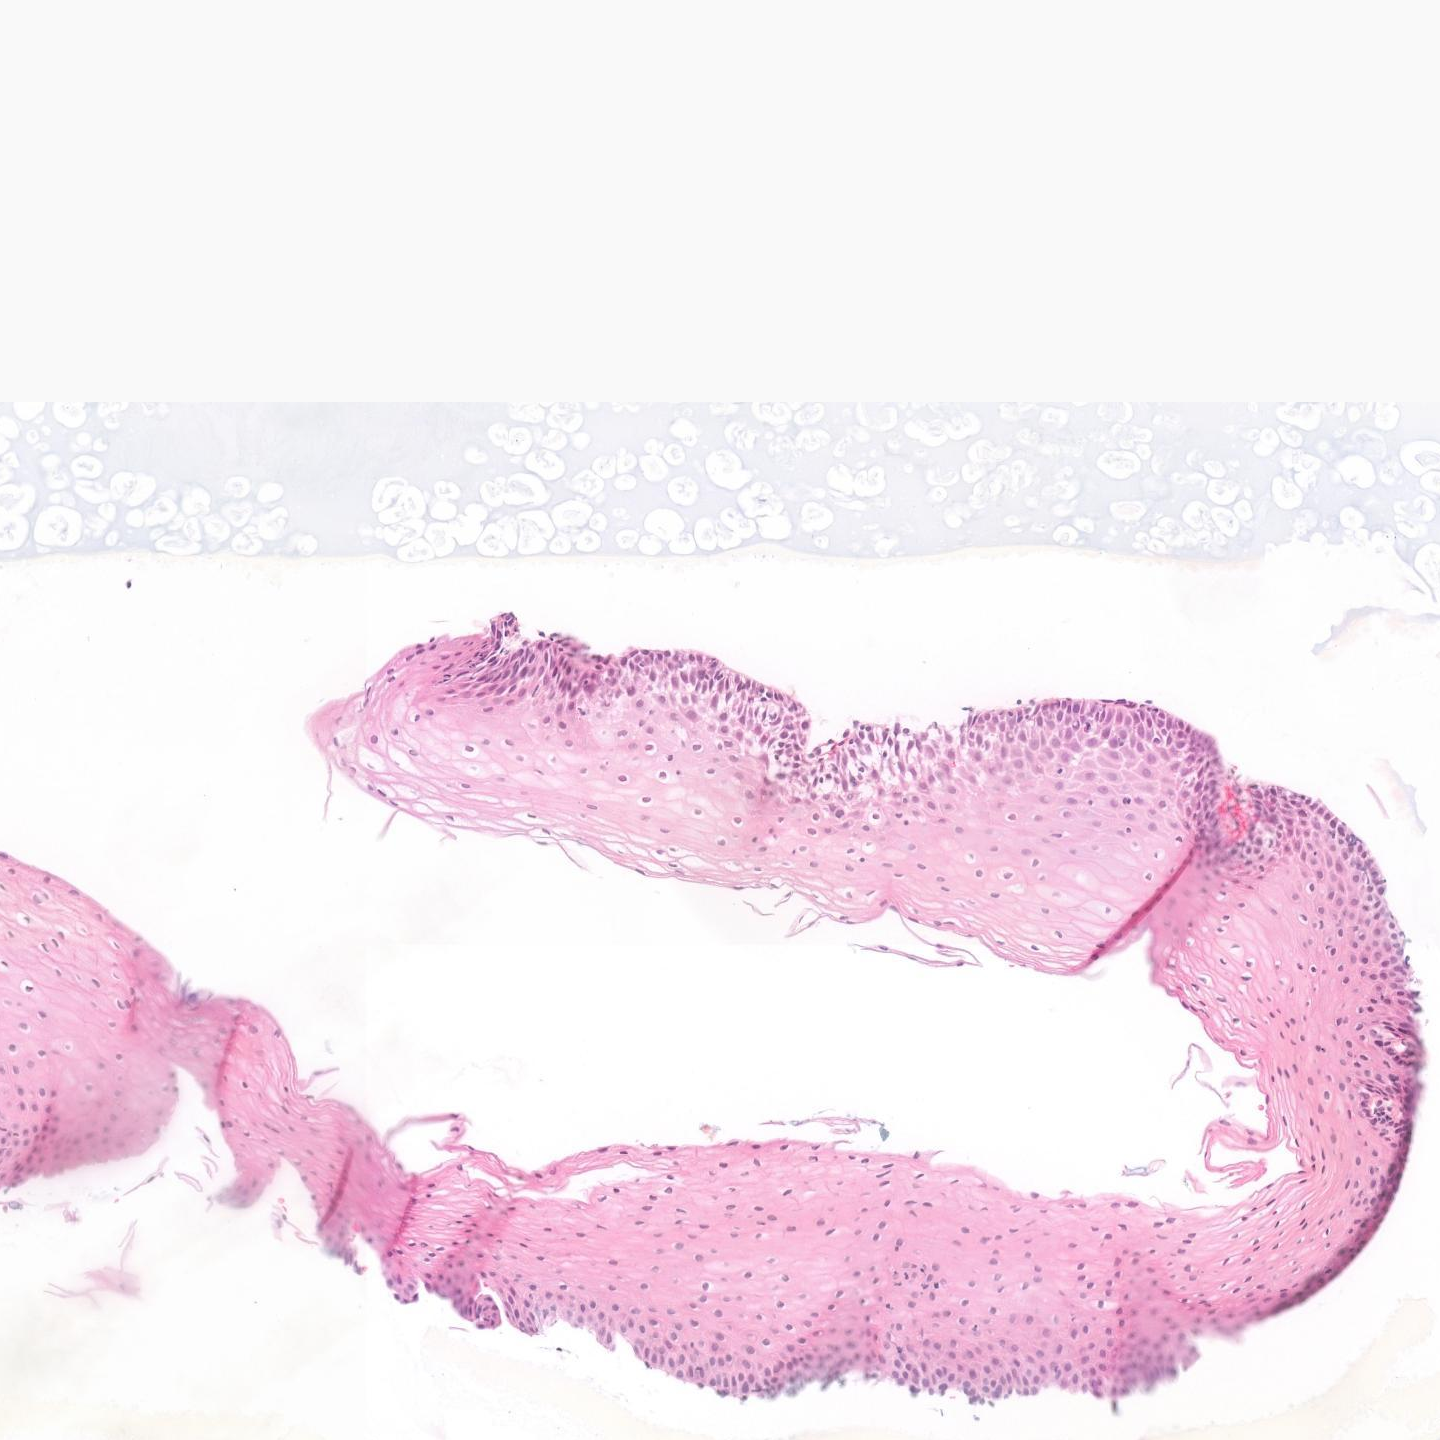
Cervical biopsy.
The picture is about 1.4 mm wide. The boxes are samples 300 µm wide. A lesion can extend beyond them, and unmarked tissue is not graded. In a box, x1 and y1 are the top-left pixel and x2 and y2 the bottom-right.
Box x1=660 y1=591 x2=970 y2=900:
Benign (normal or subnormal).